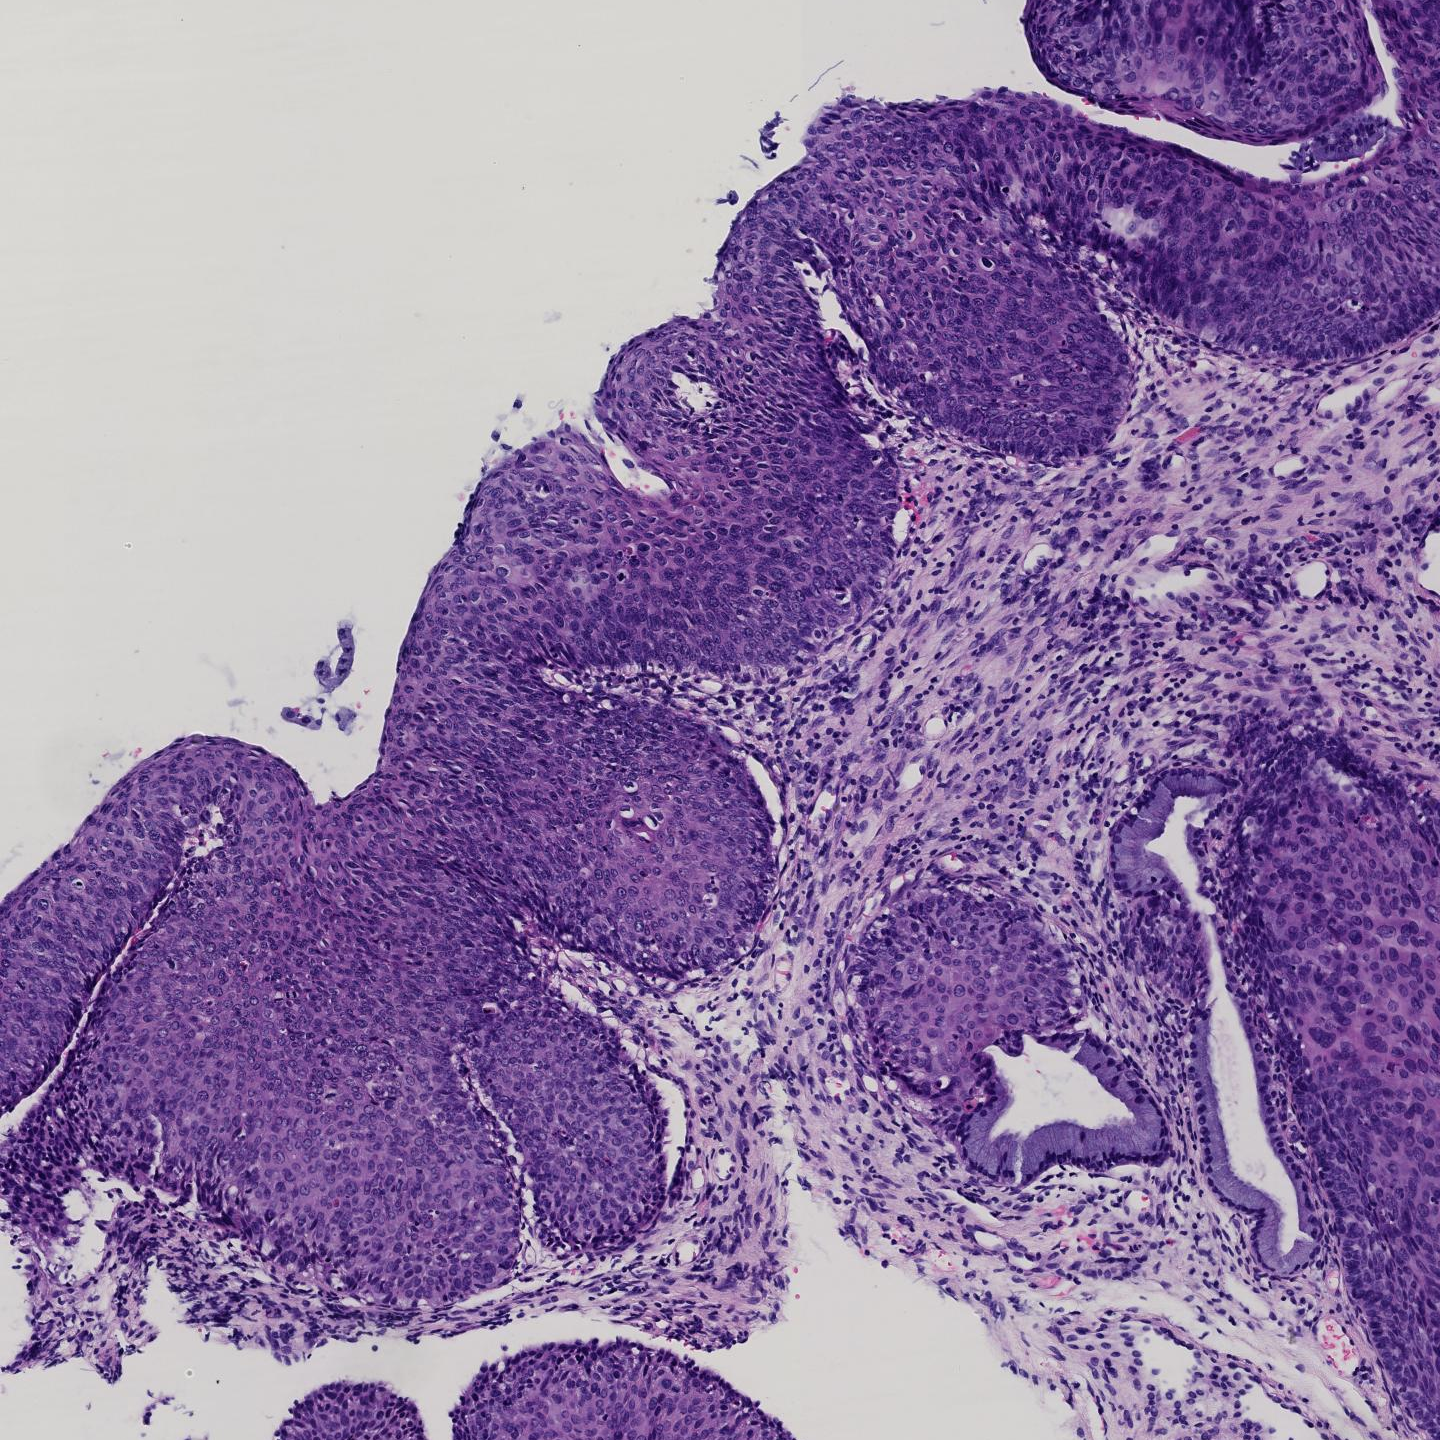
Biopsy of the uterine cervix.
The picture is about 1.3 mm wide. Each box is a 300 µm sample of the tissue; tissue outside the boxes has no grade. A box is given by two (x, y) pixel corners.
HSIL (high-grade squamous intraepithelial lesion): (968, 139)-(1299, 471); (606, 496)-(938, 827); (291, 898)-(623, 1229)